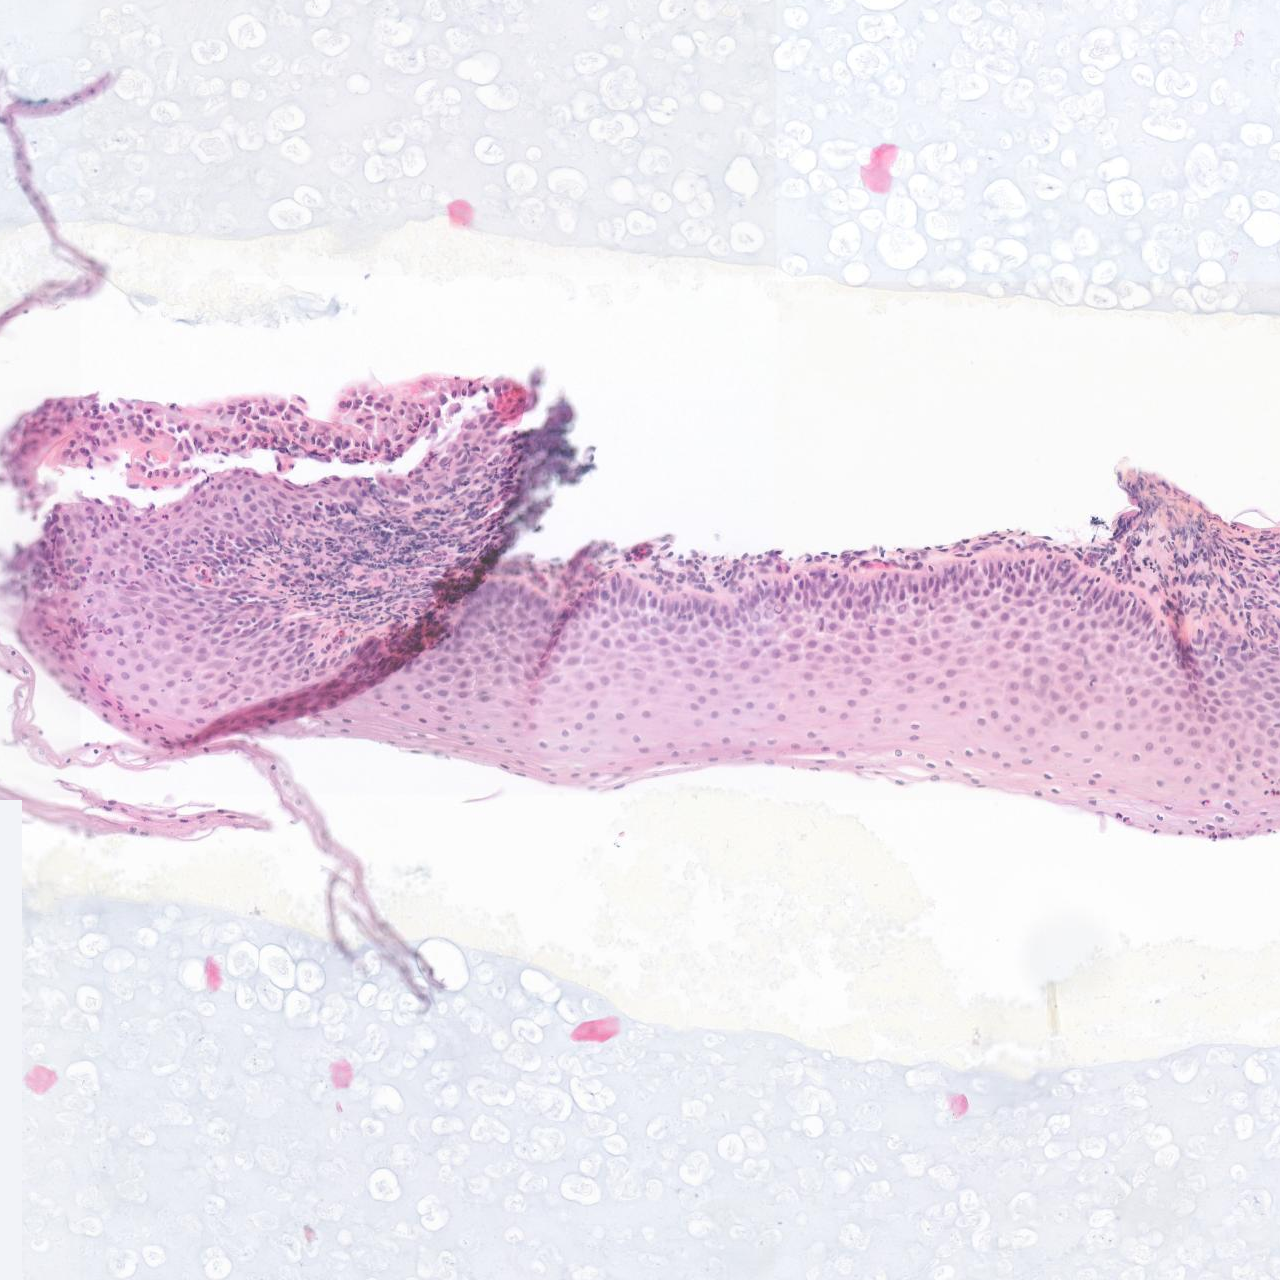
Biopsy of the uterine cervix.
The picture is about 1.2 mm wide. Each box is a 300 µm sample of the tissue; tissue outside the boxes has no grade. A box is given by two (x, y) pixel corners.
Benign: (477, 426)-(786, 735); (843, 400)-(1152, 709)